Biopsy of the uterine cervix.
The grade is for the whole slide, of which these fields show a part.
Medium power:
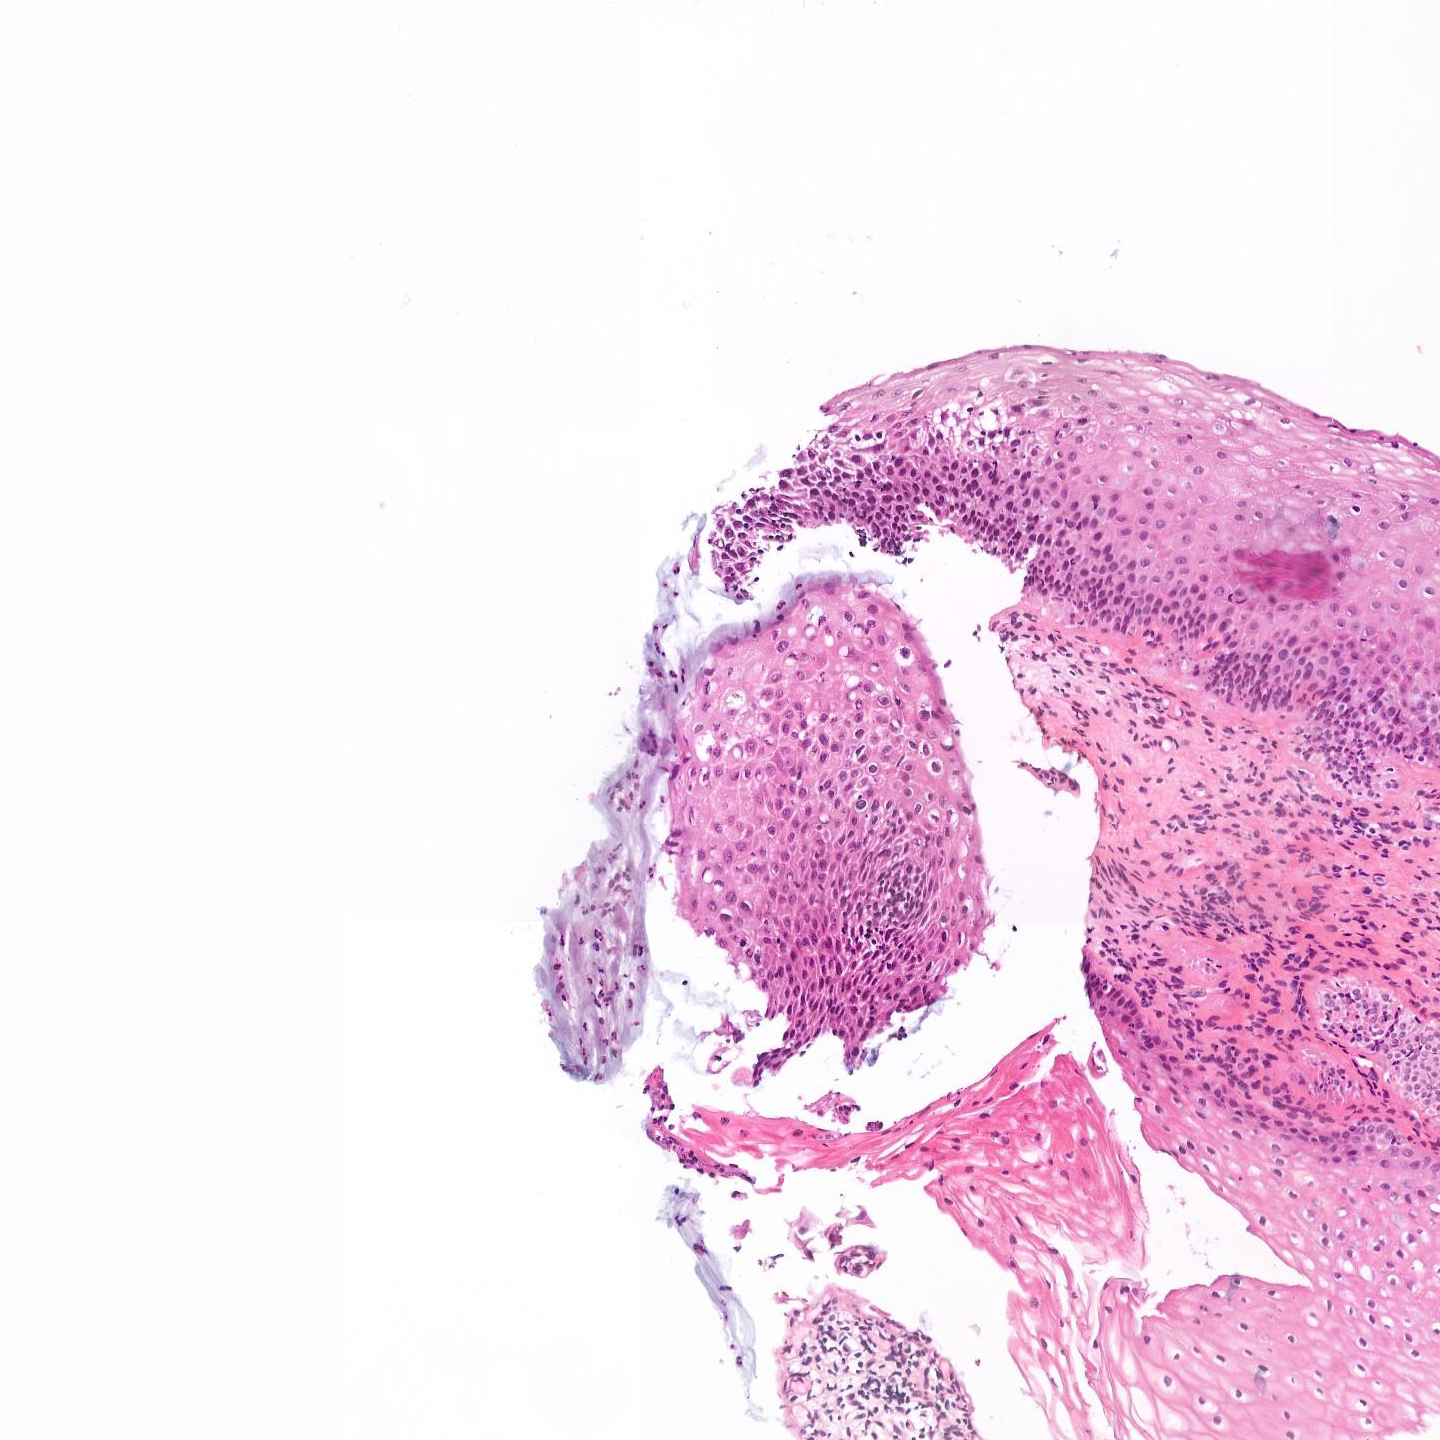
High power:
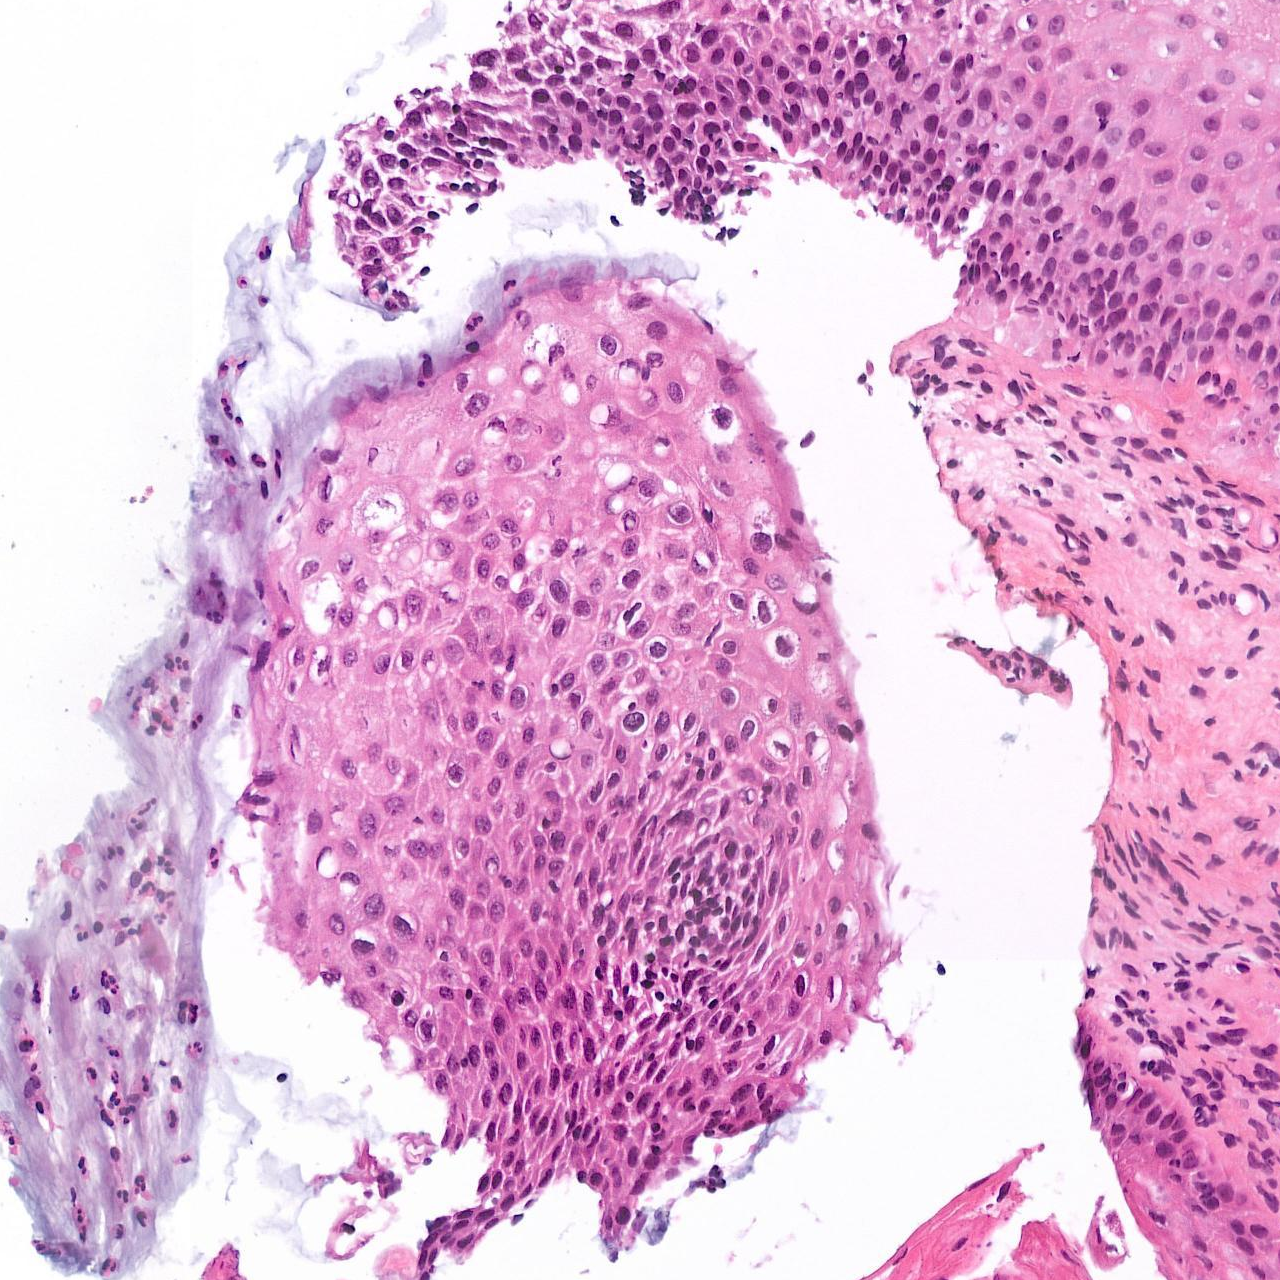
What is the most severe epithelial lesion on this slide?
LSIL (low-grade squamous intraepithelial lesion).